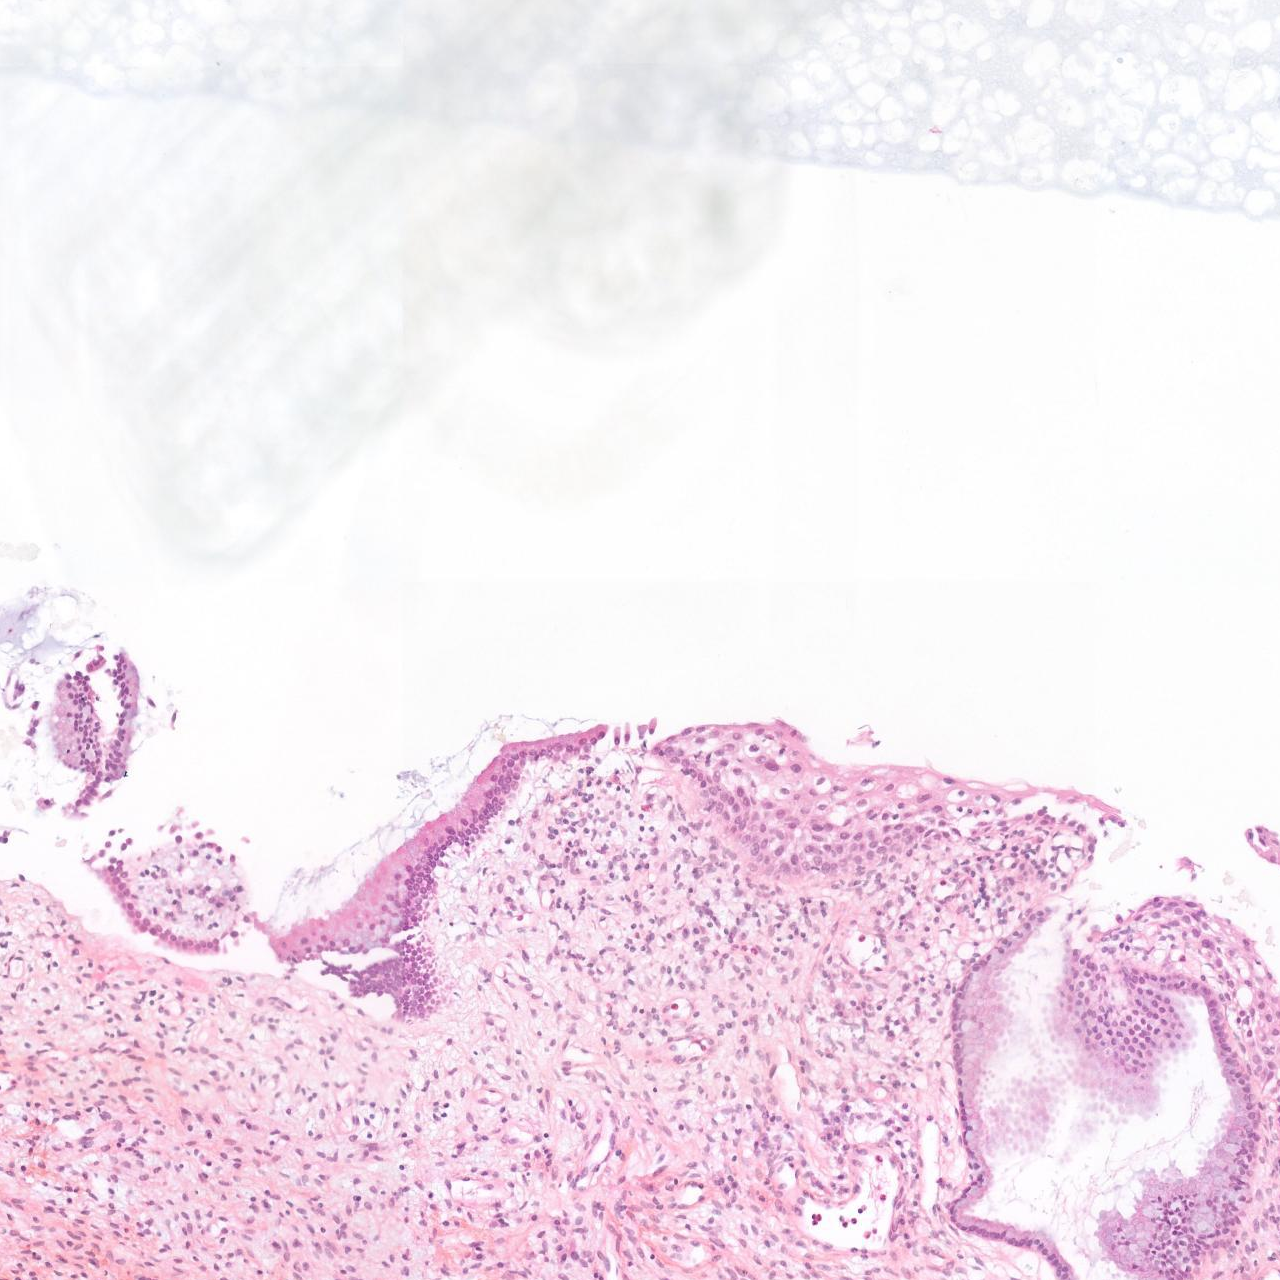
Cervical biopsy.
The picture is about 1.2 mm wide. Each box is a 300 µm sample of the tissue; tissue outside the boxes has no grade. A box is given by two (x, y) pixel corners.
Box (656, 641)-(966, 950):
Benign.